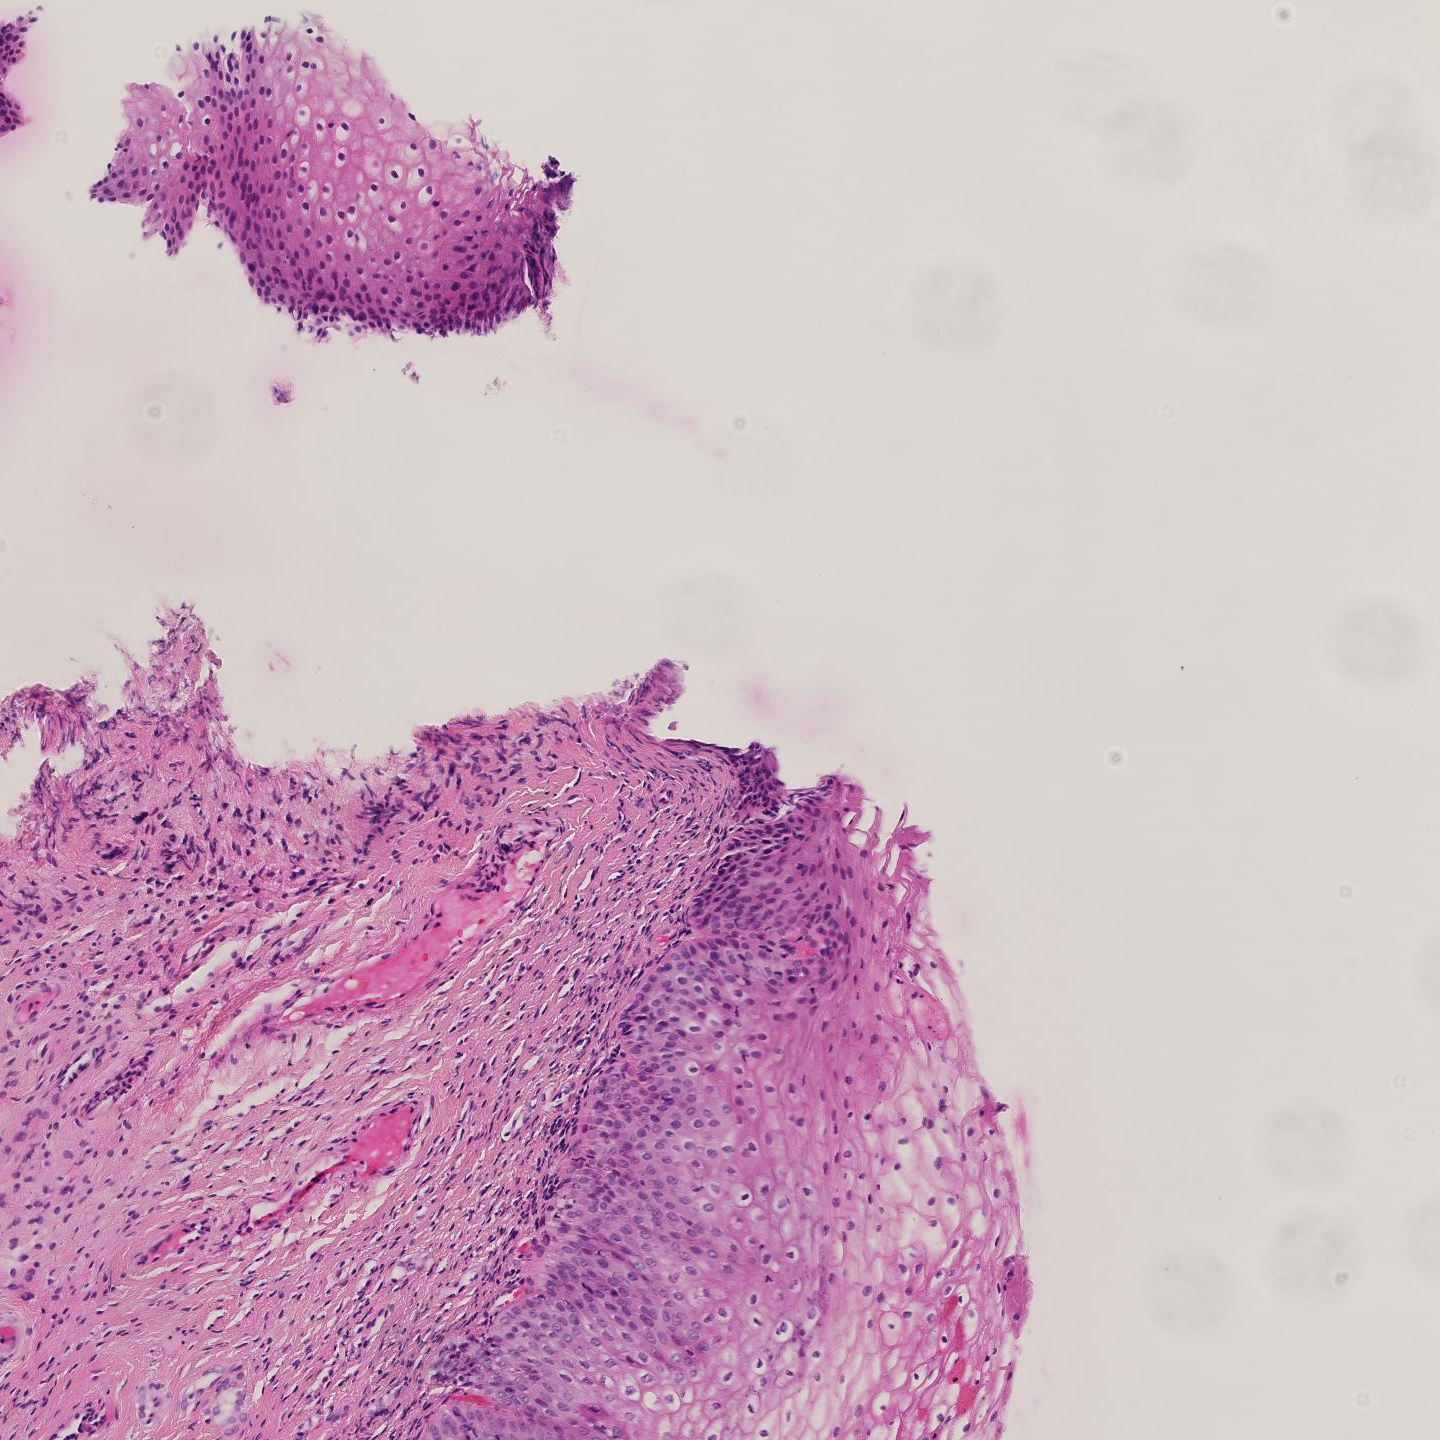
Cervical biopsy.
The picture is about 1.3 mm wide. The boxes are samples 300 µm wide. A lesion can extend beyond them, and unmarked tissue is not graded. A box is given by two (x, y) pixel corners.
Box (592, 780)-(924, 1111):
Benign.
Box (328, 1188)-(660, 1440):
Benign.